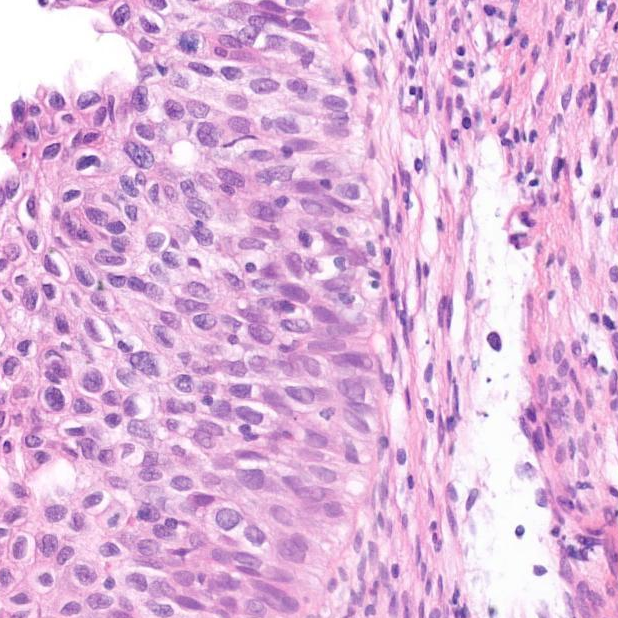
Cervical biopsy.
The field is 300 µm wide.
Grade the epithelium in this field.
HSIL (high-grade squamous intraepithelial lesion).